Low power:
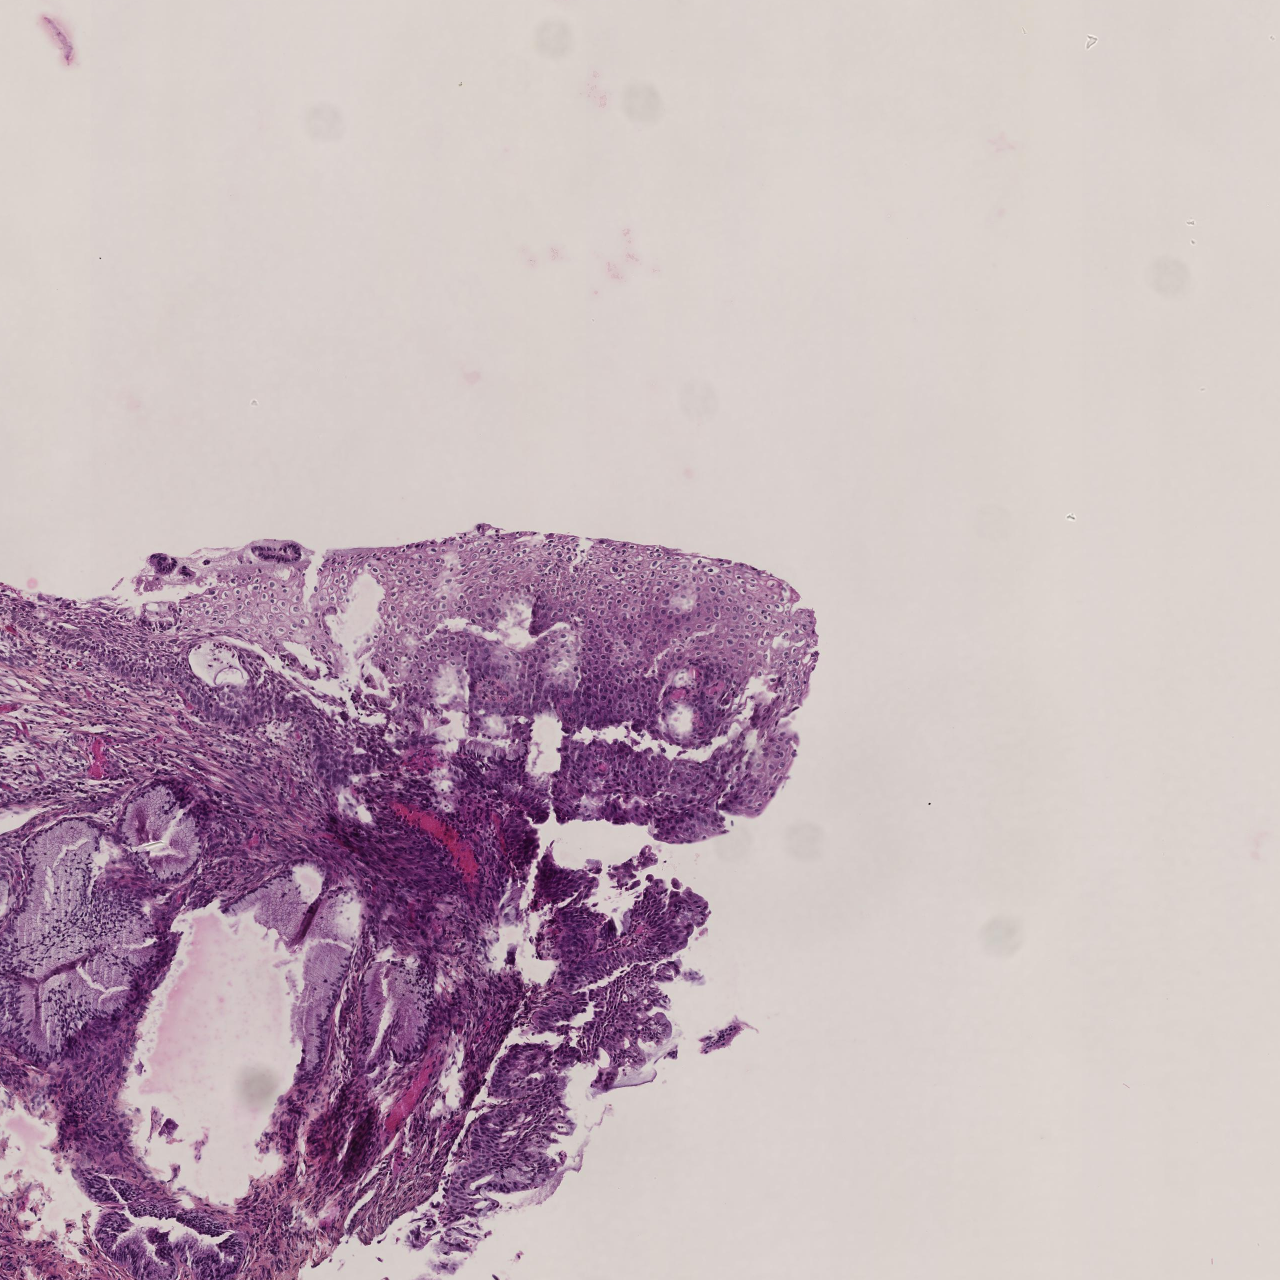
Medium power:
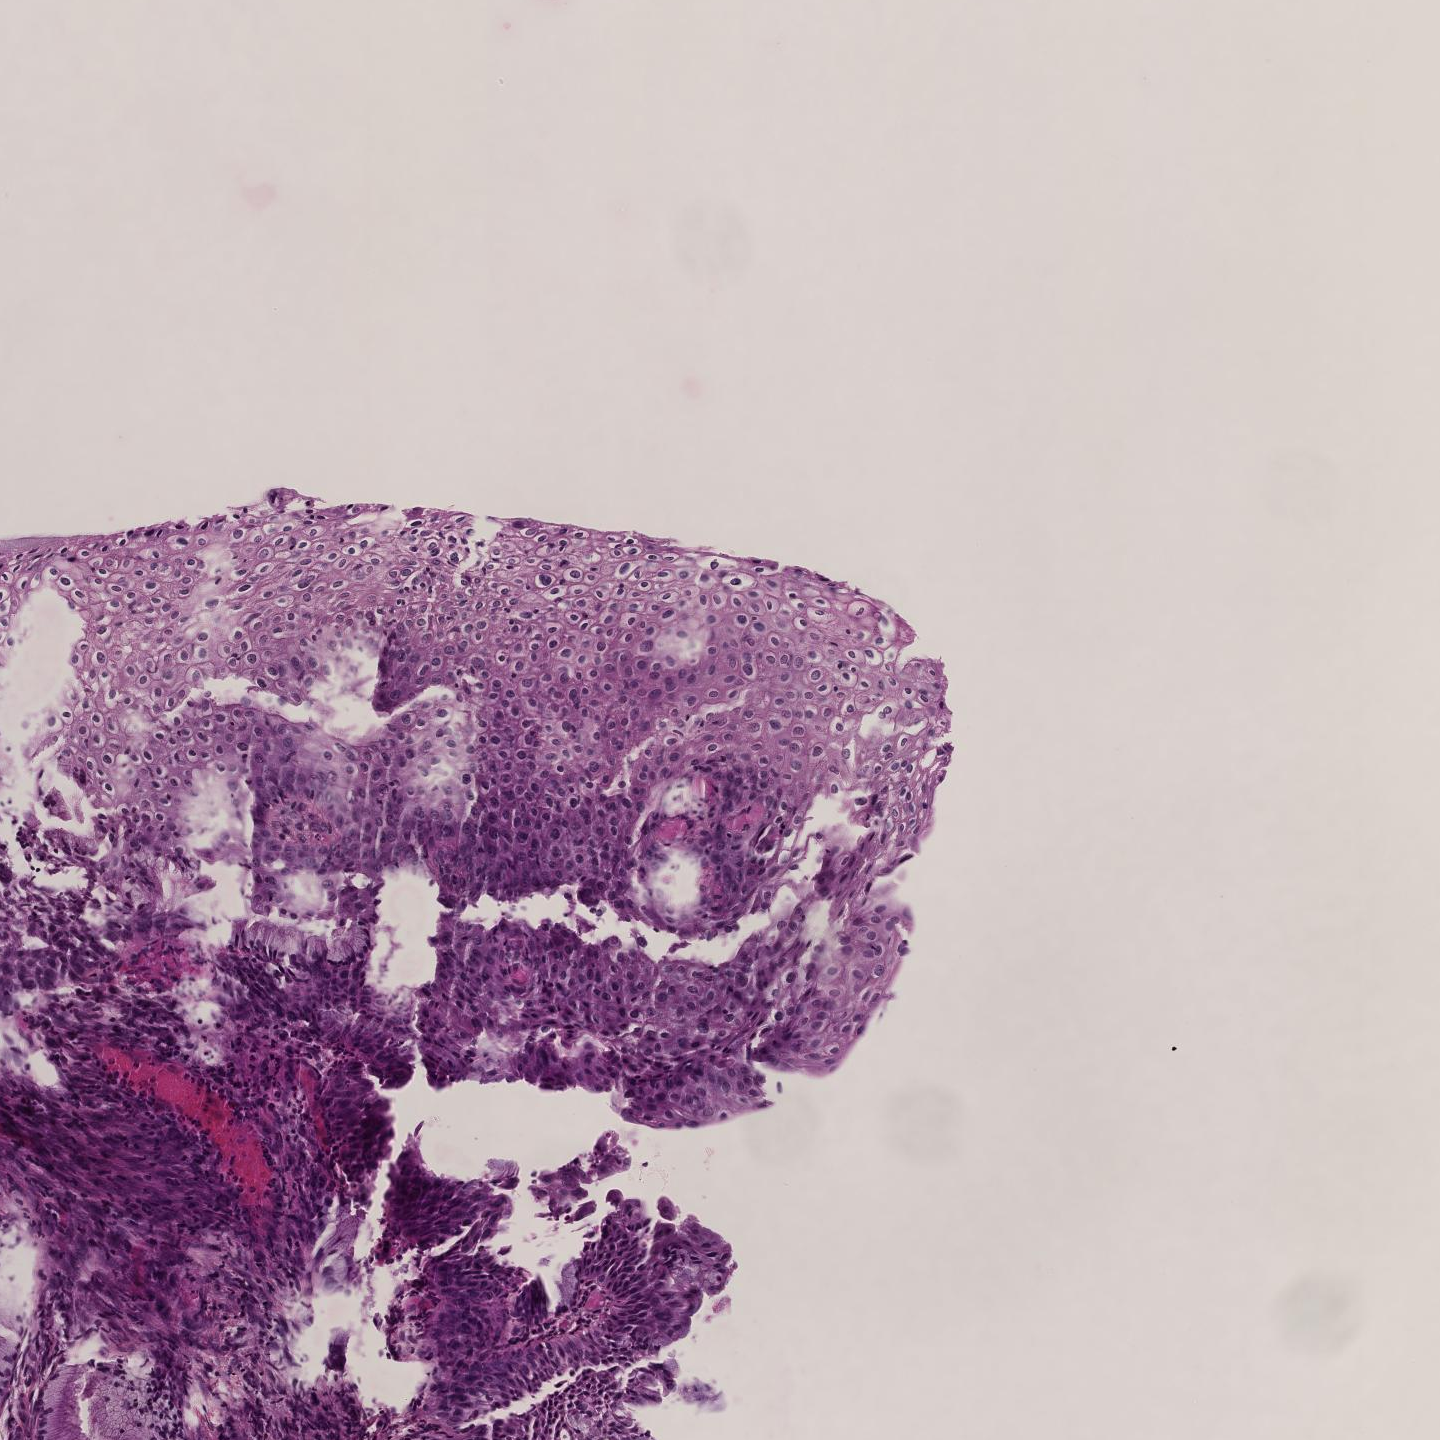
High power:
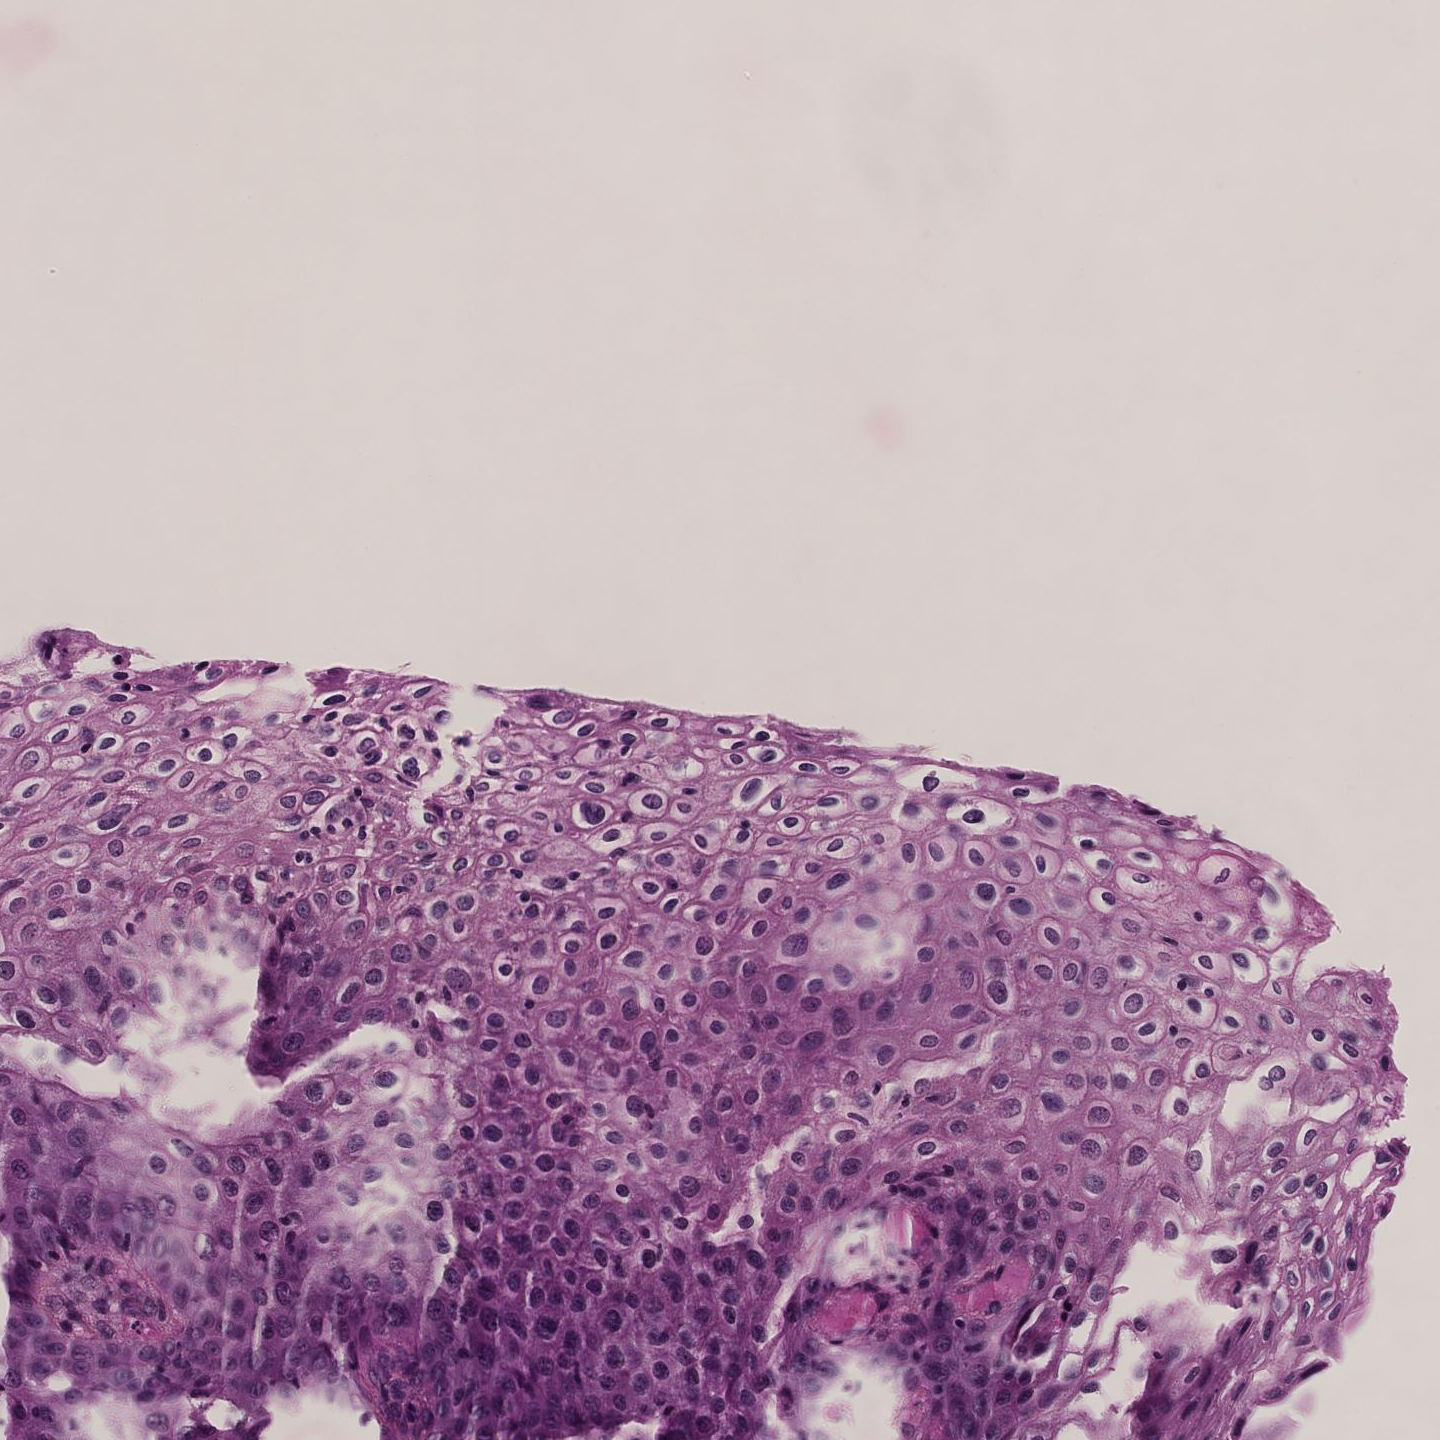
Cervical biopsy.
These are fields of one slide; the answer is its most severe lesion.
Slide grade: low-grade squamous intraepithelial lesion.